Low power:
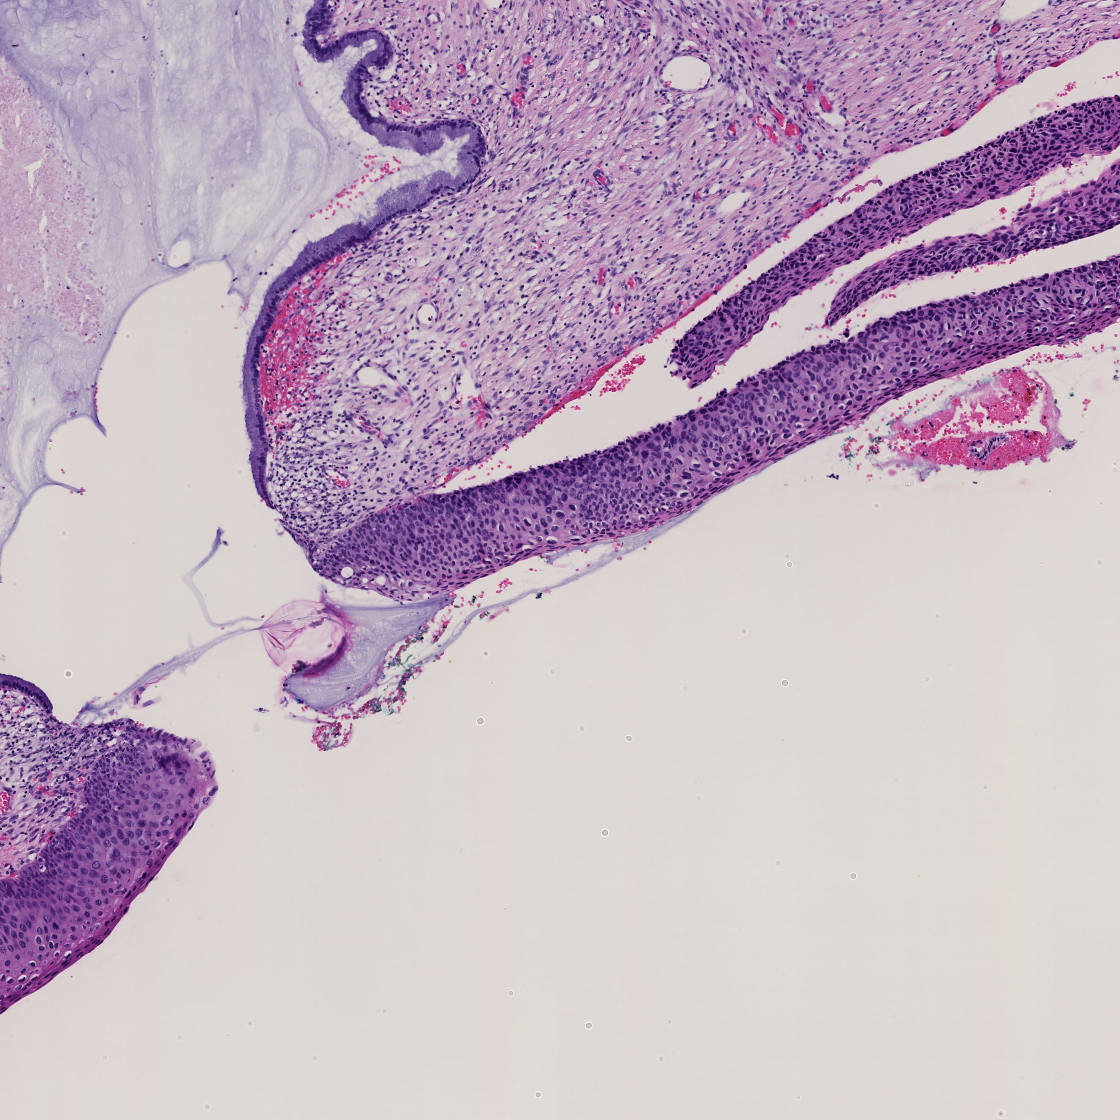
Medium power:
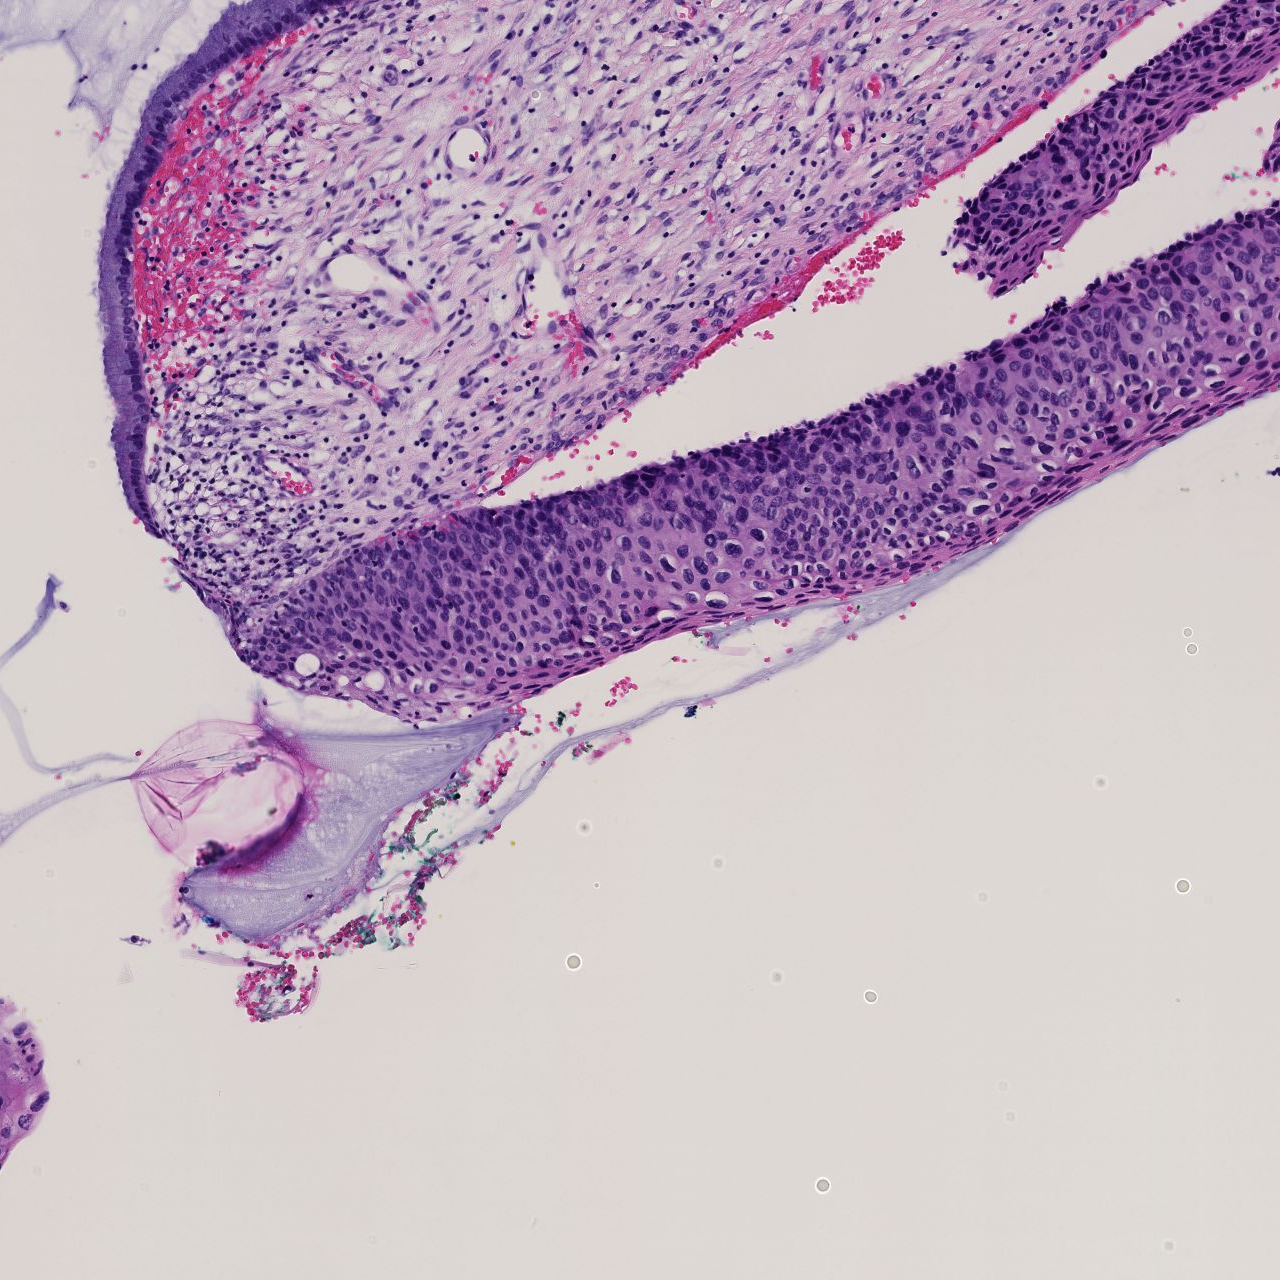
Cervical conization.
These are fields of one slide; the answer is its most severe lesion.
Slide grade: HSIL (high-grade squamous intraepithelial lesion).